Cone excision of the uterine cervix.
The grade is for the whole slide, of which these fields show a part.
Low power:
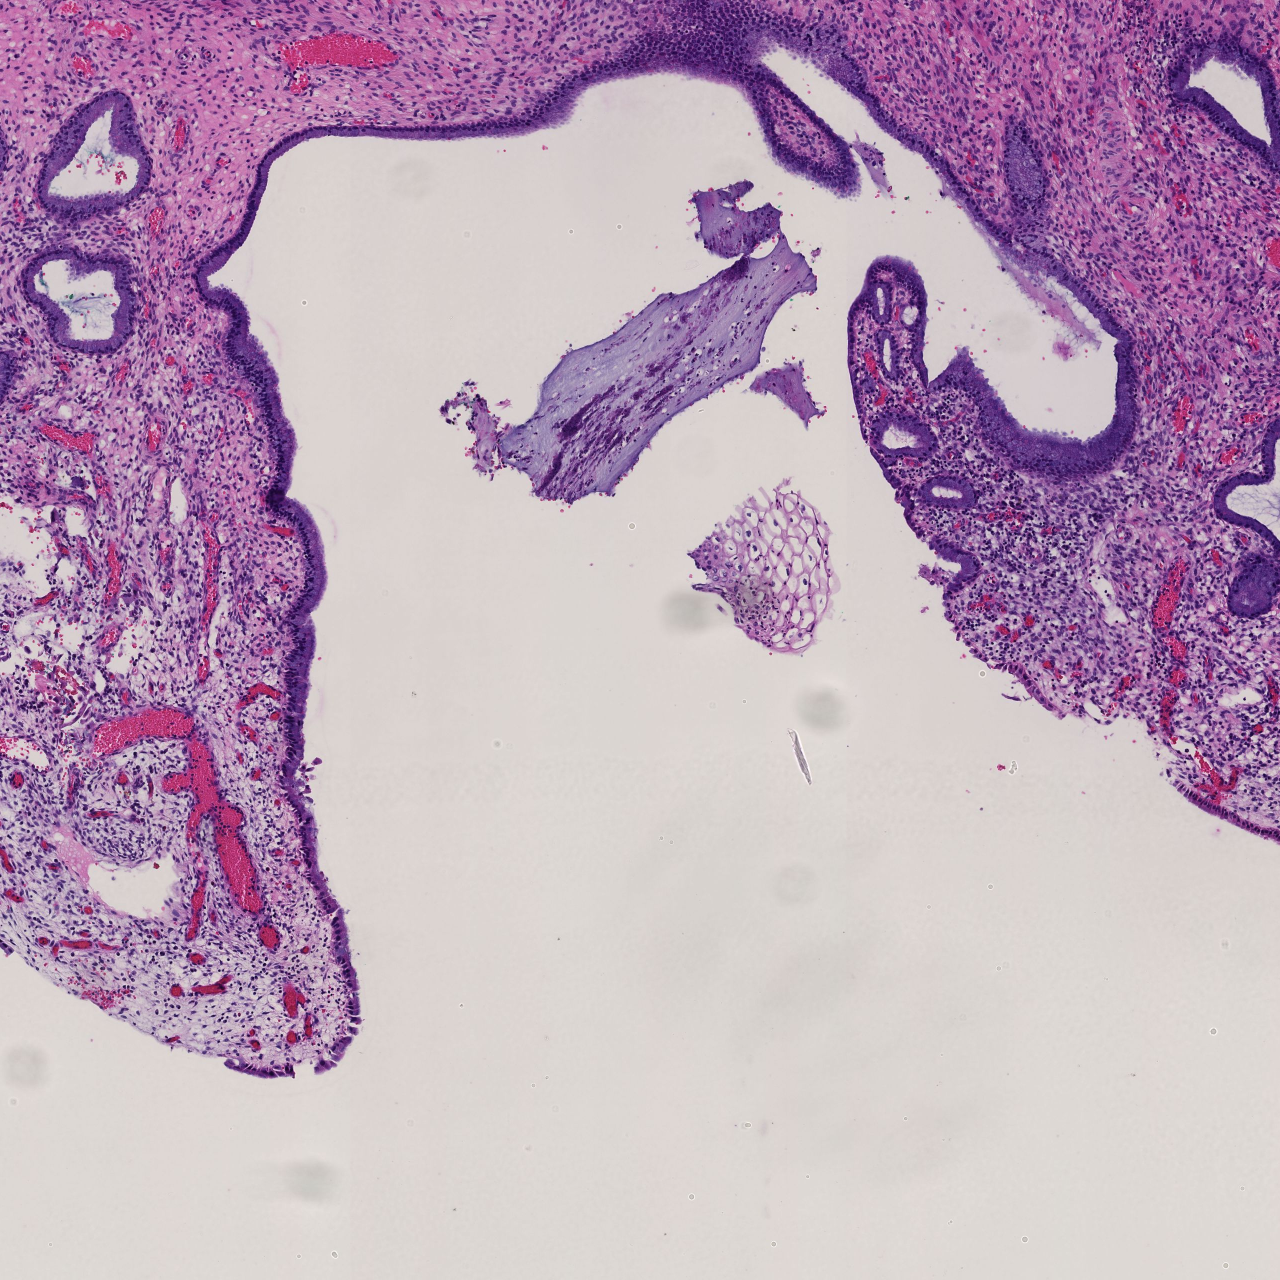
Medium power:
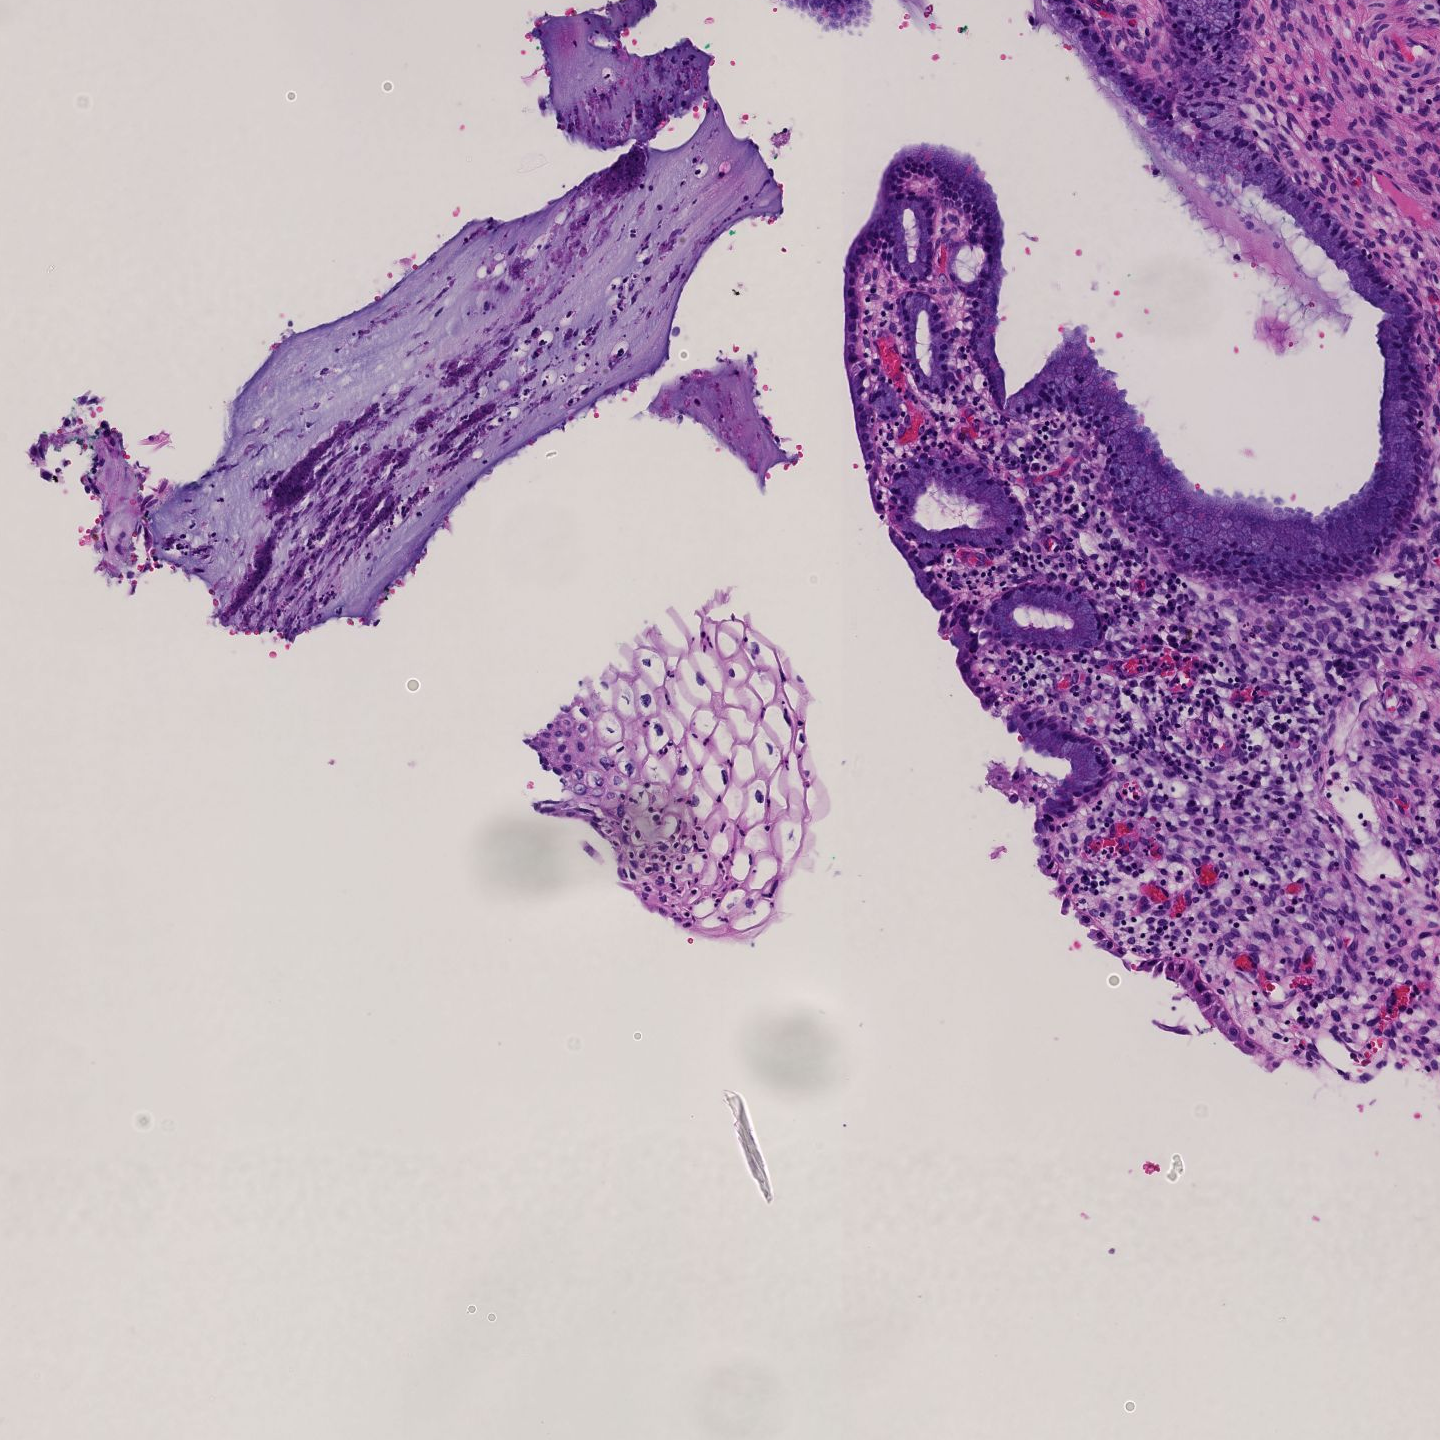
Slide grade: LSIL (low-grade squamous intraepithelial lesion).